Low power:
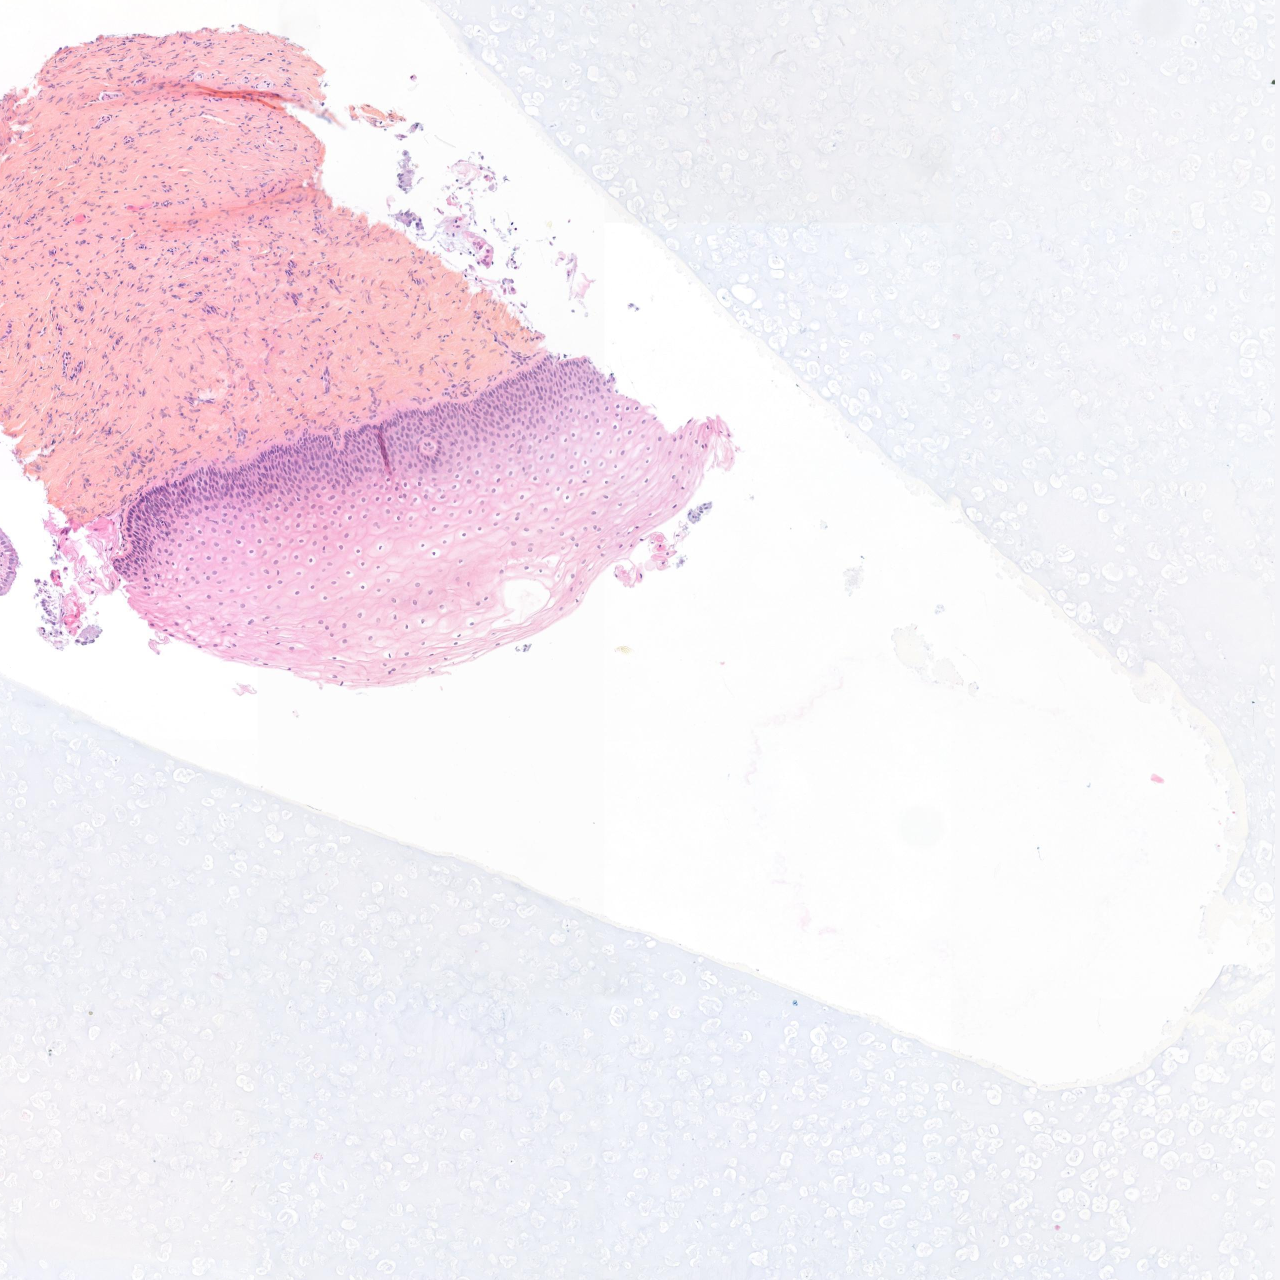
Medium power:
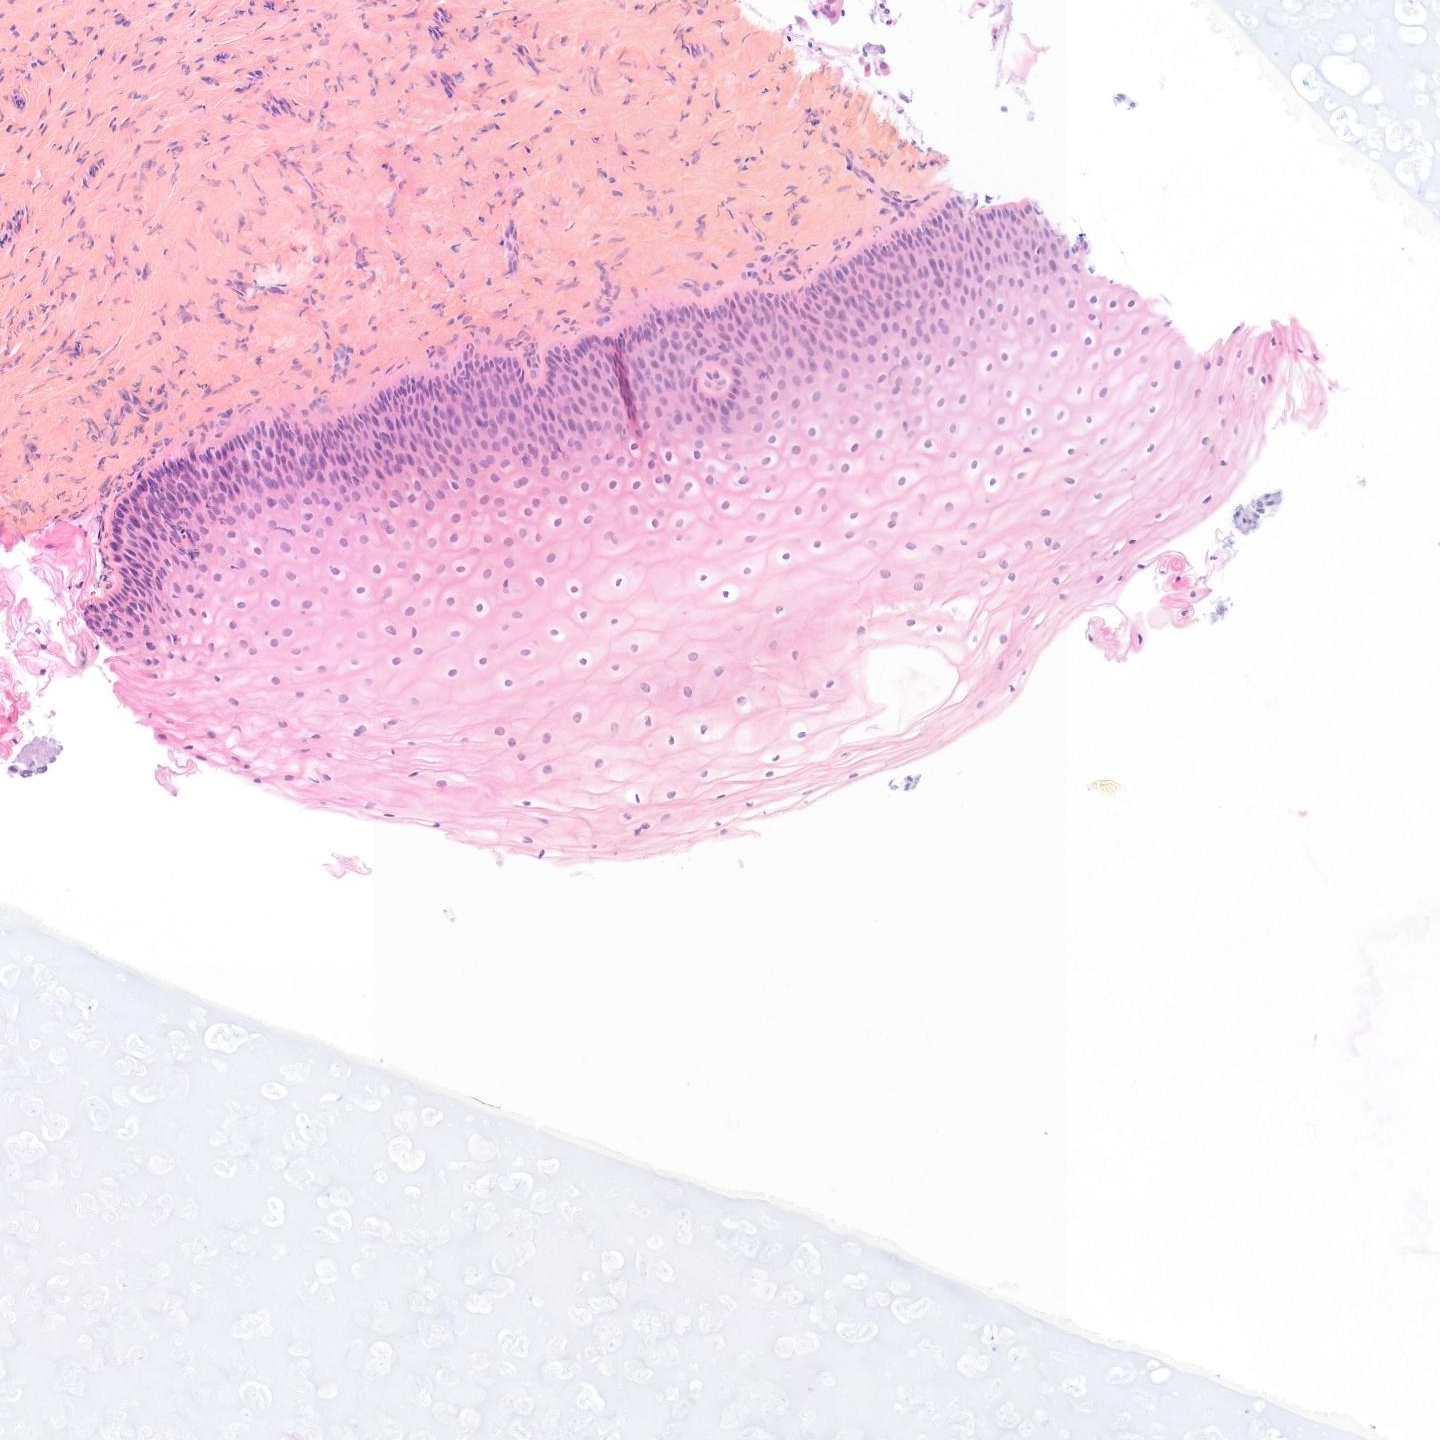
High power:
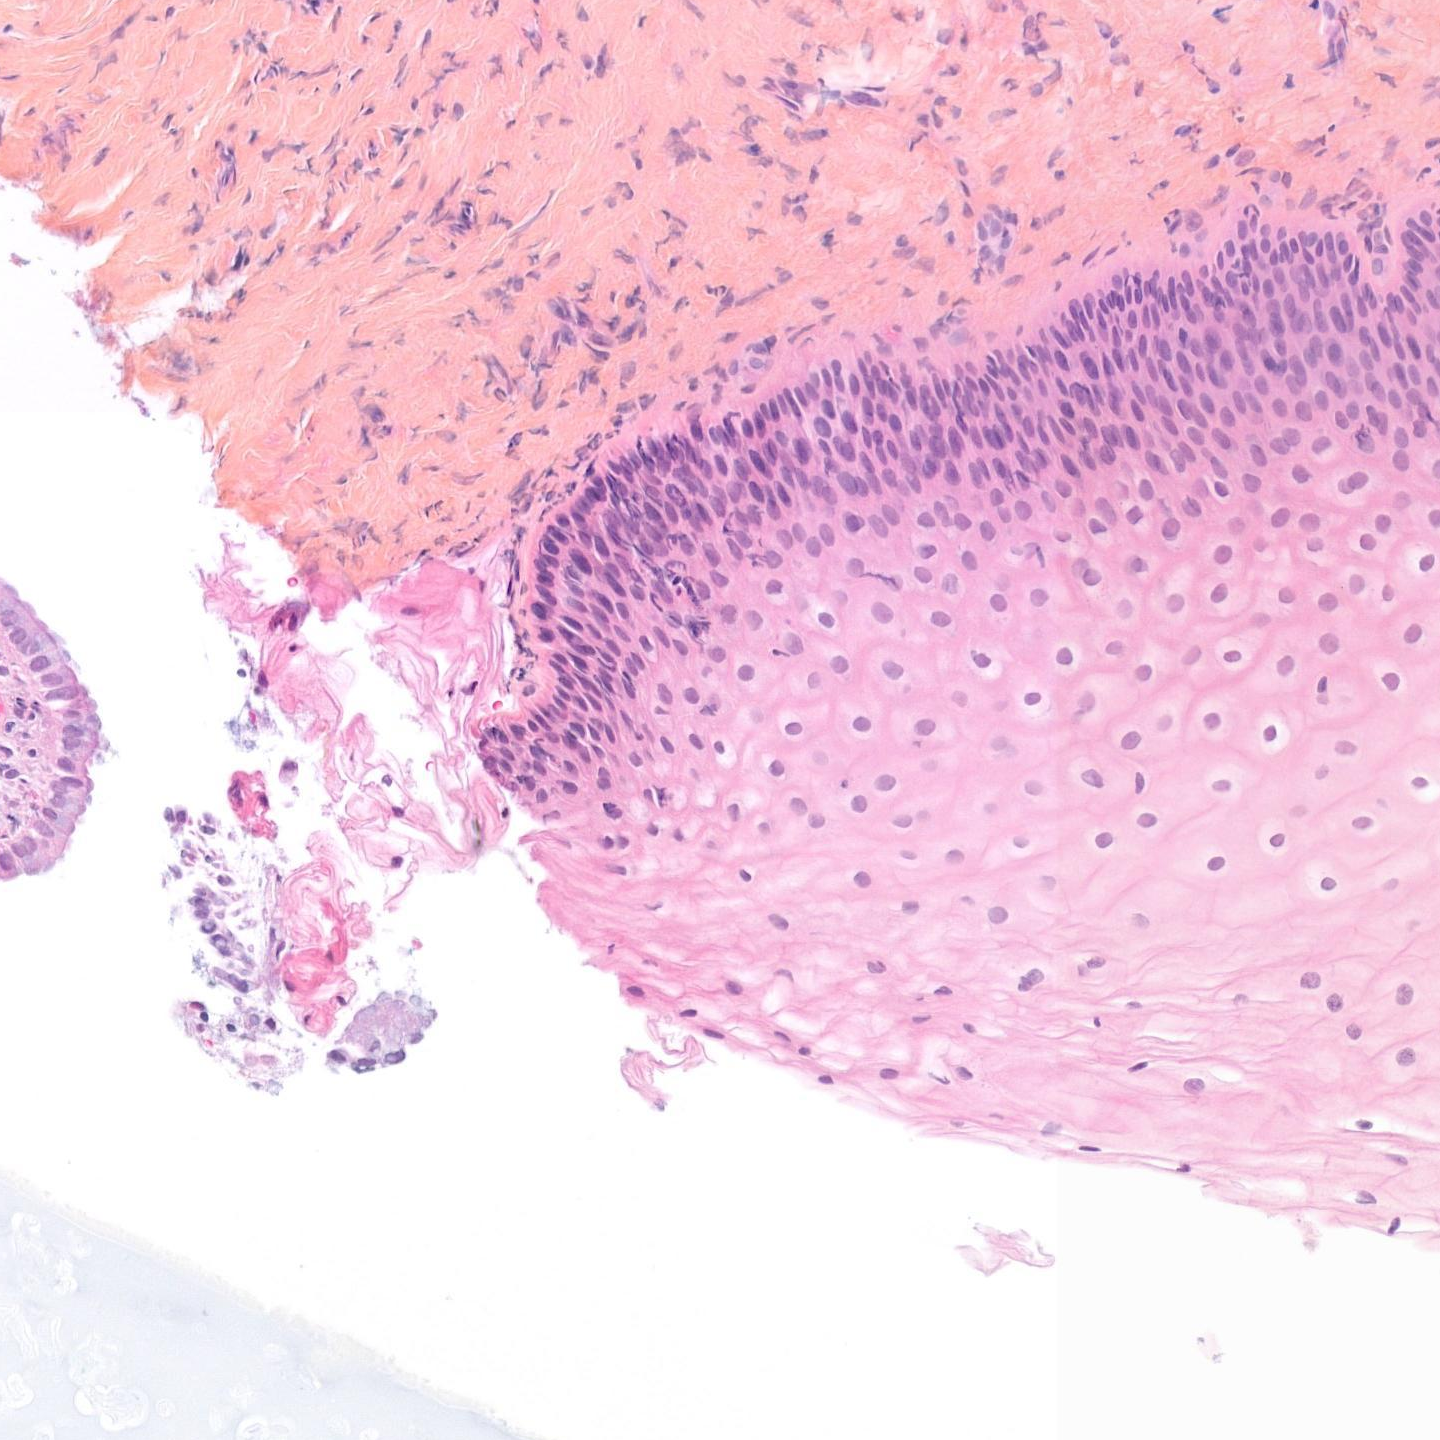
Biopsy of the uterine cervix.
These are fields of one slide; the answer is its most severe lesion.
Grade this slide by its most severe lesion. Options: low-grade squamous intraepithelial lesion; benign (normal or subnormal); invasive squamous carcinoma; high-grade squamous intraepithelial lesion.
Benign (normal or subnormal).